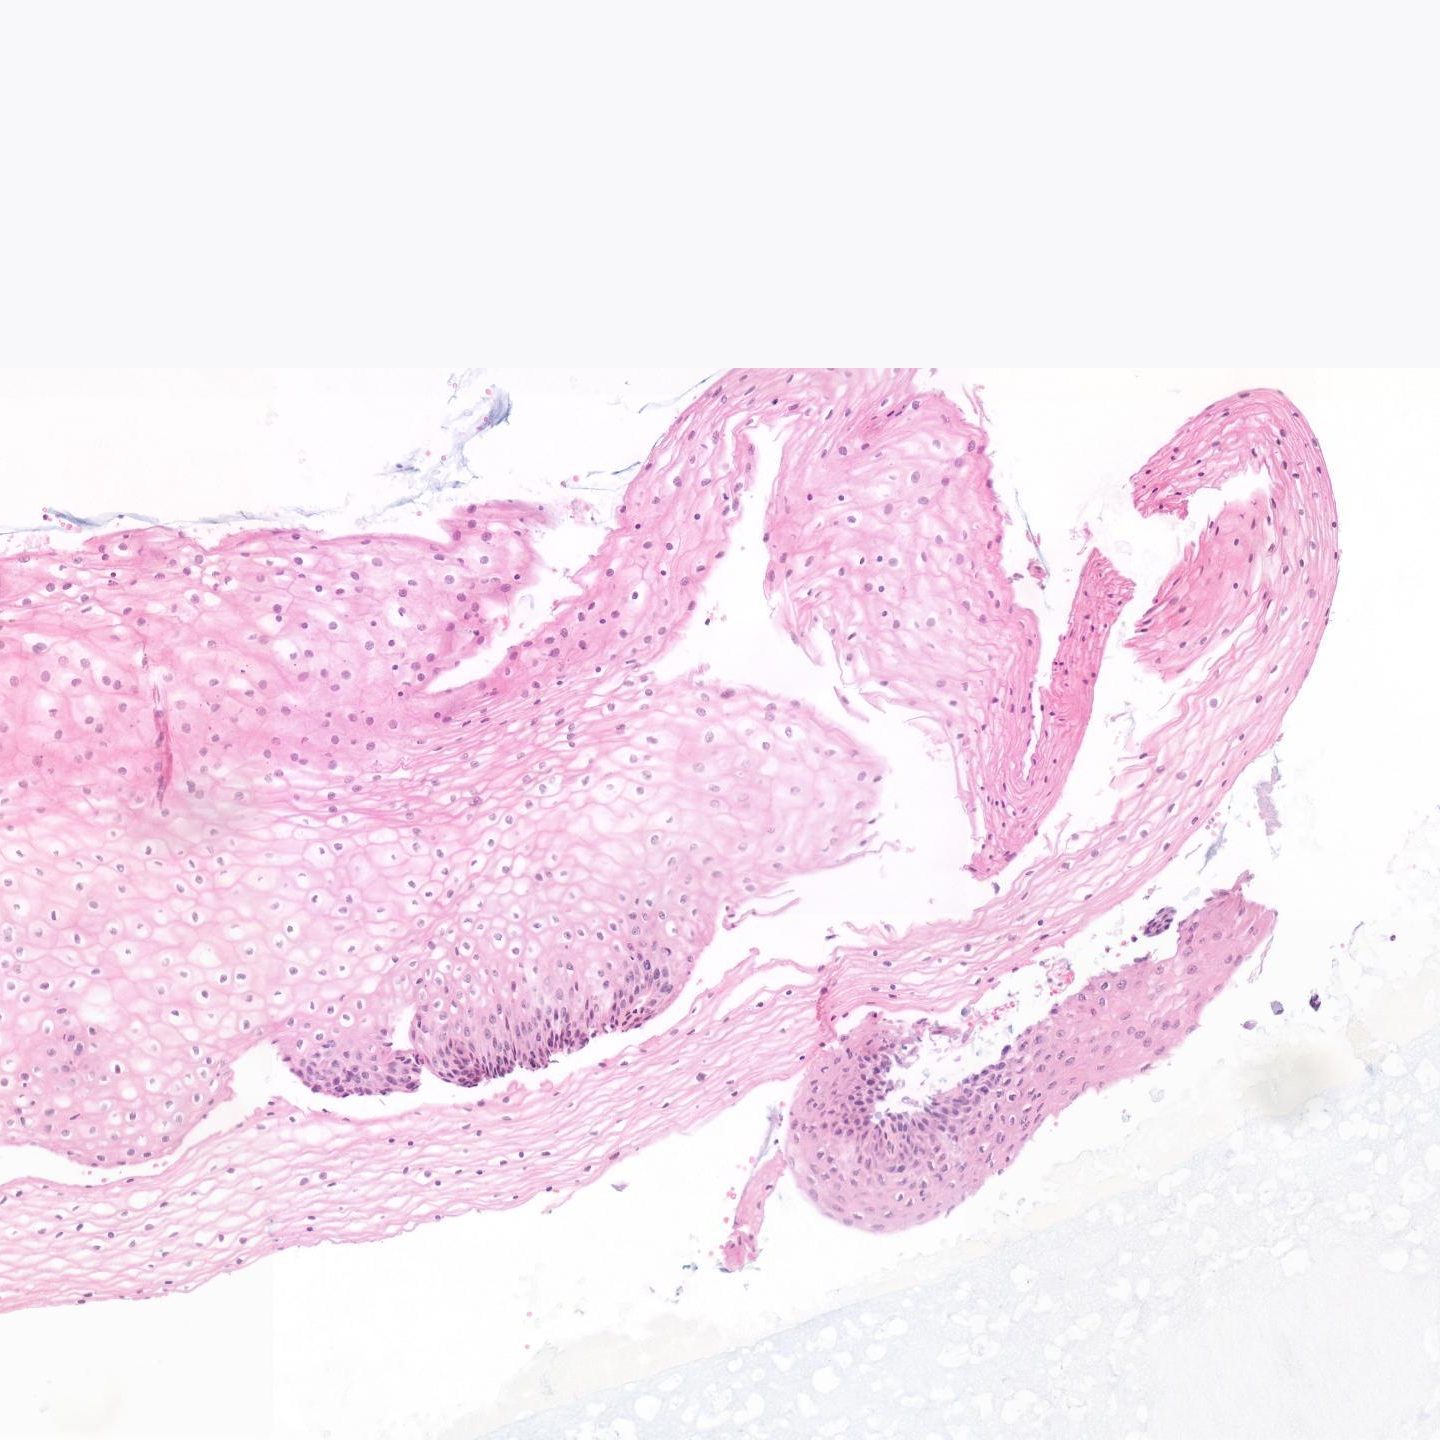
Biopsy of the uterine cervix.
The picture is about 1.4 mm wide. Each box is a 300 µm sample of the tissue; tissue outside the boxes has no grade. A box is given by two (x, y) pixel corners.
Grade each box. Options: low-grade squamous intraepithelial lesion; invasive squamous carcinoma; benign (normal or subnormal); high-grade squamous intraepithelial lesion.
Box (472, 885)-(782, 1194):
Benign (normal or subnormal).
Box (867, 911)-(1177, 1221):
Benign (normal or subnormal).